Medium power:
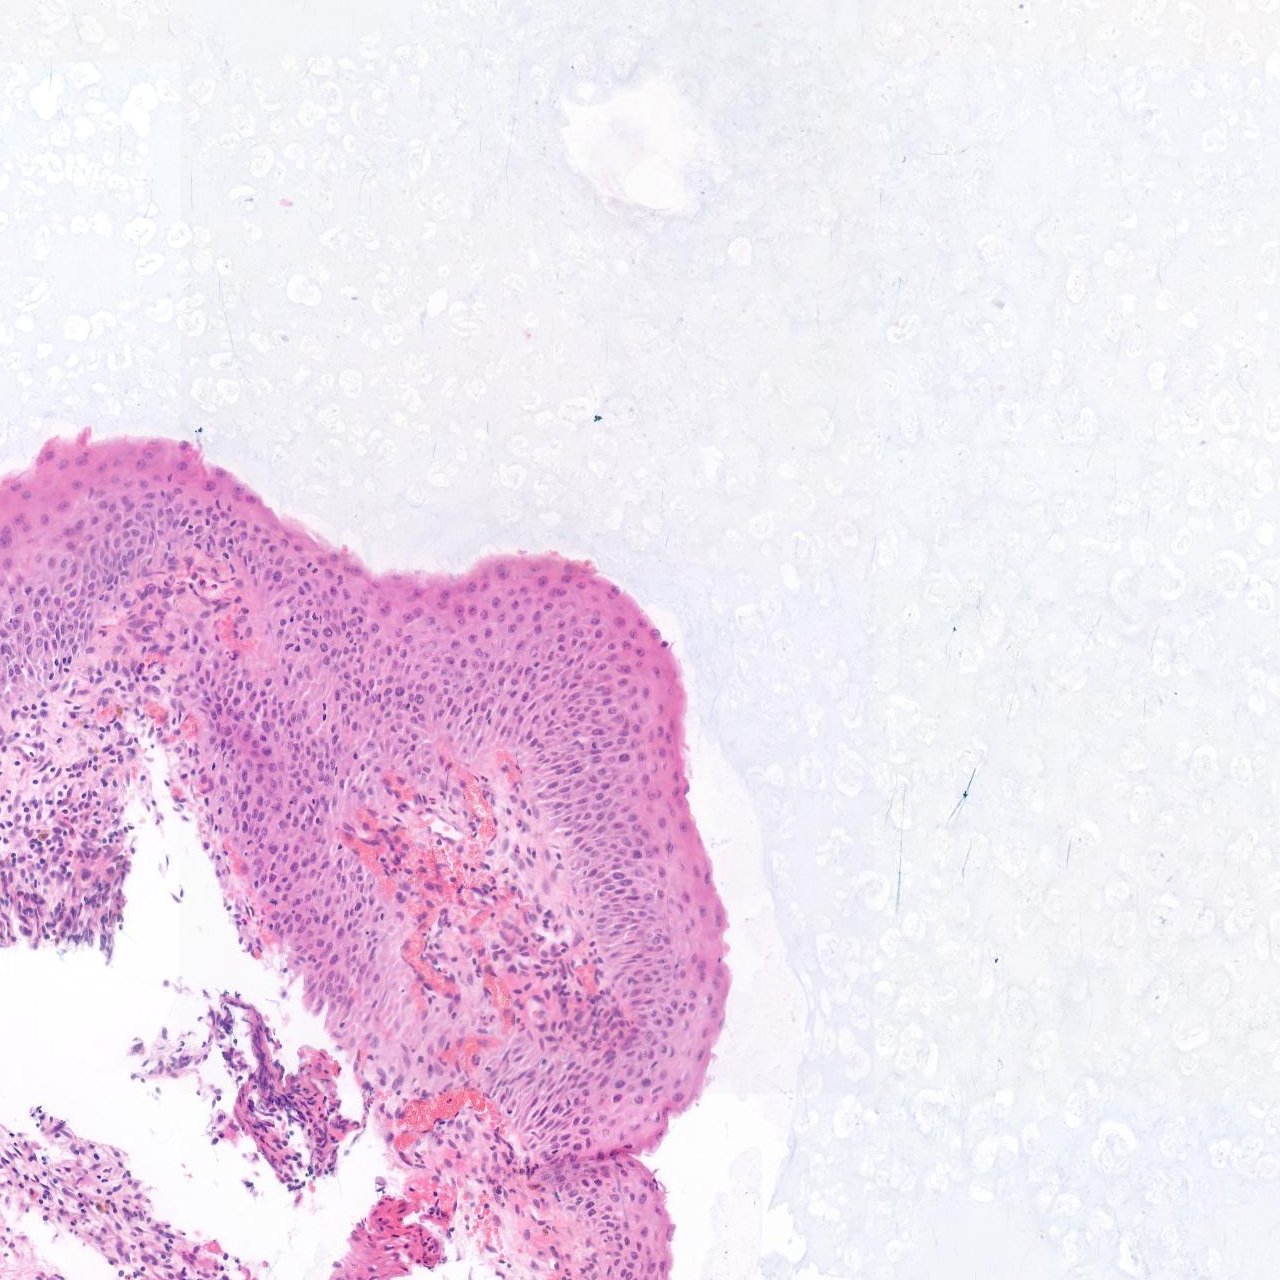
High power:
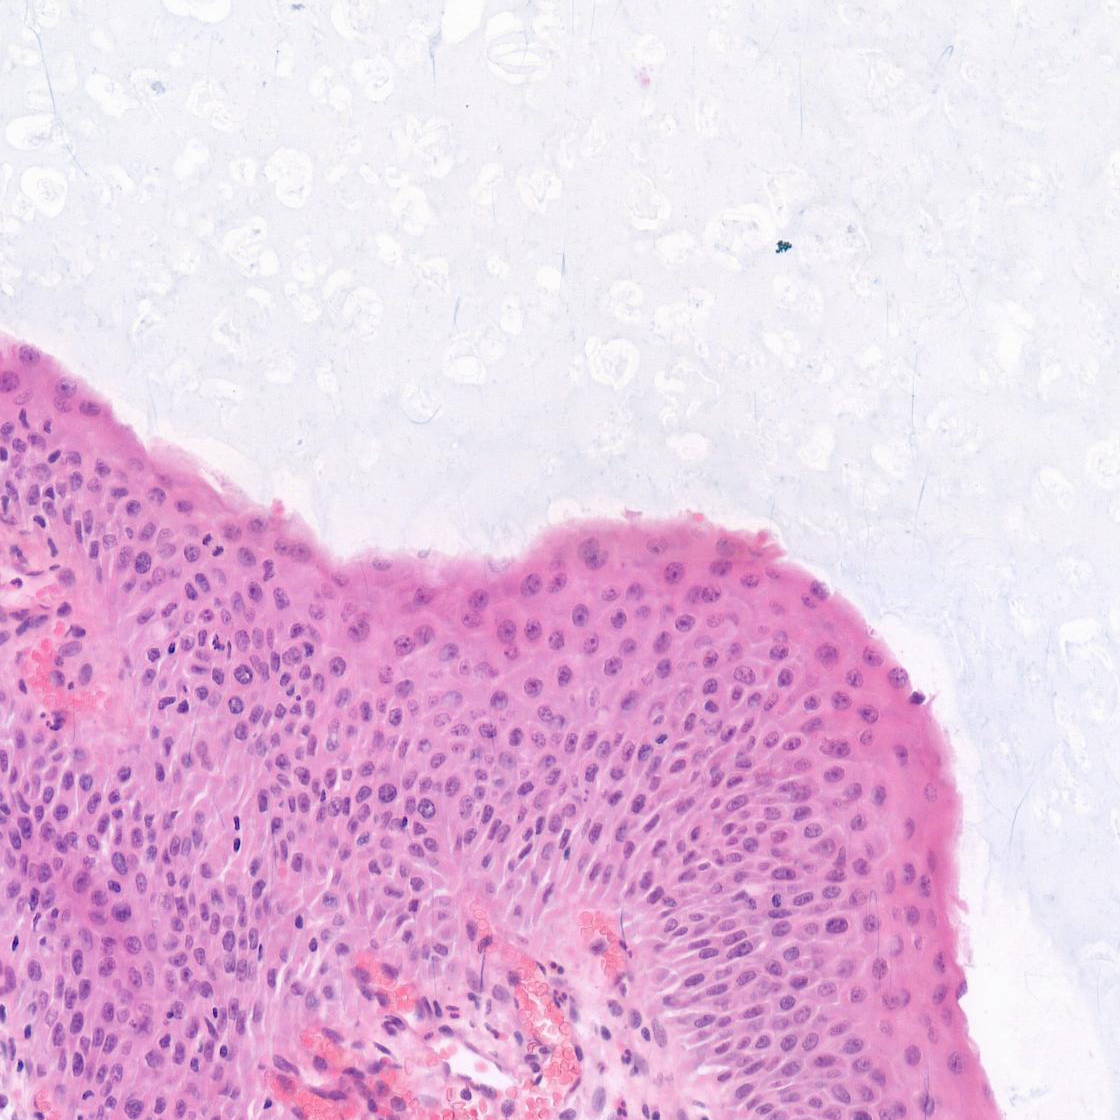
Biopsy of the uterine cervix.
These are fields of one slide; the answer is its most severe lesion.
Most severe finding on the slide: LSIL (low-grade squamous intraepithelial lesion).